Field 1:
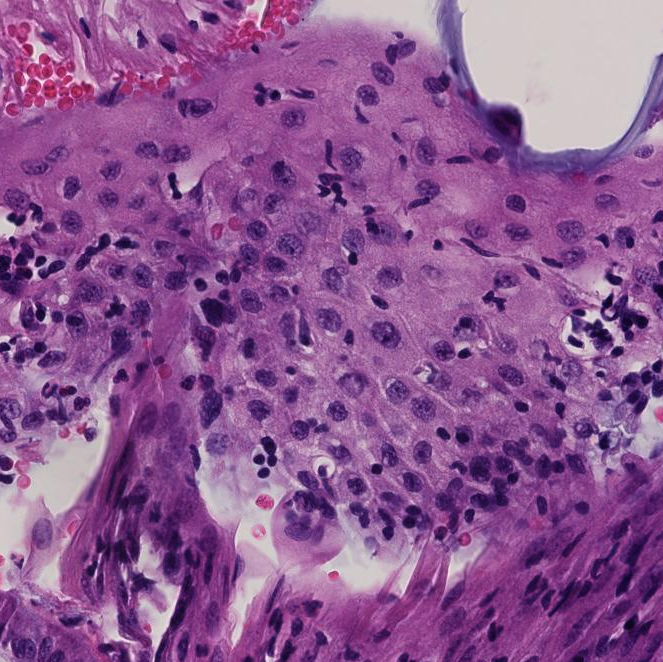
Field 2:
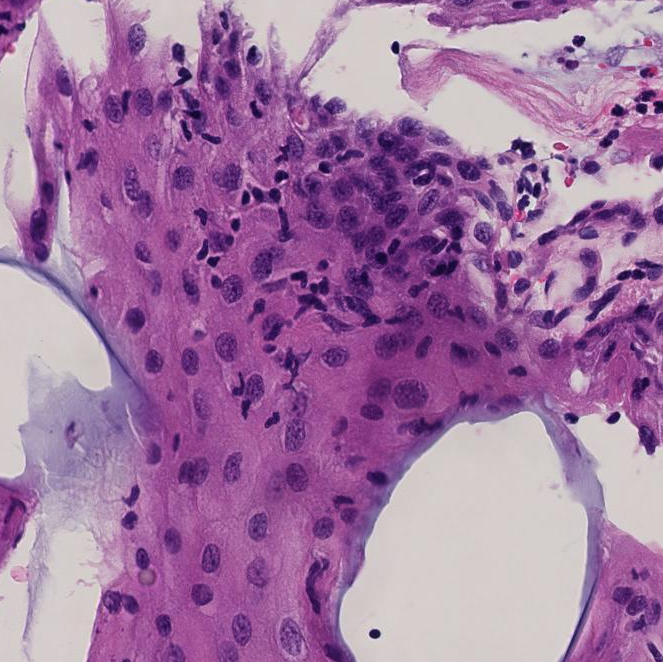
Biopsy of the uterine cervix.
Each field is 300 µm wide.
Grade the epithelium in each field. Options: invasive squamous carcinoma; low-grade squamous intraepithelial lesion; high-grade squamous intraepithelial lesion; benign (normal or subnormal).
Field 1: benign (normal or subnormal).
Field 2: benign (normal or subnormal).